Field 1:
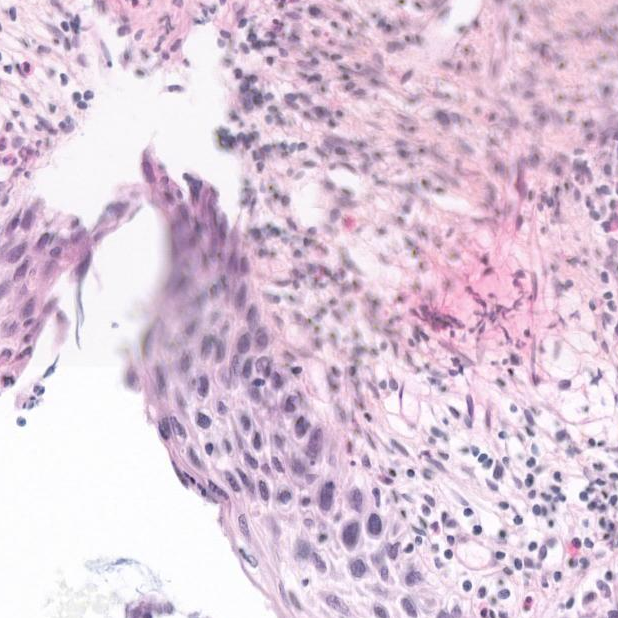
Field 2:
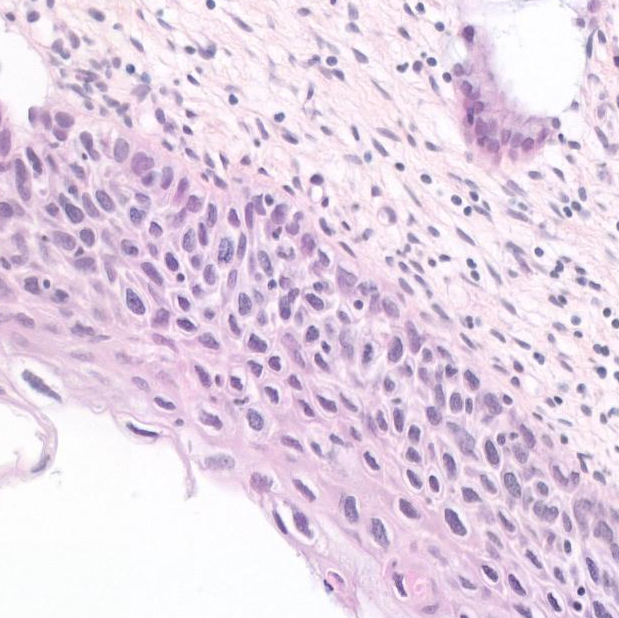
Cervical biopsy.
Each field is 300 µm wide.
Field 1: HSIL (high-grade squamous intraepithelial lesion).
Field 2: HSIL (high-grade squamous intraepithelial lesion).